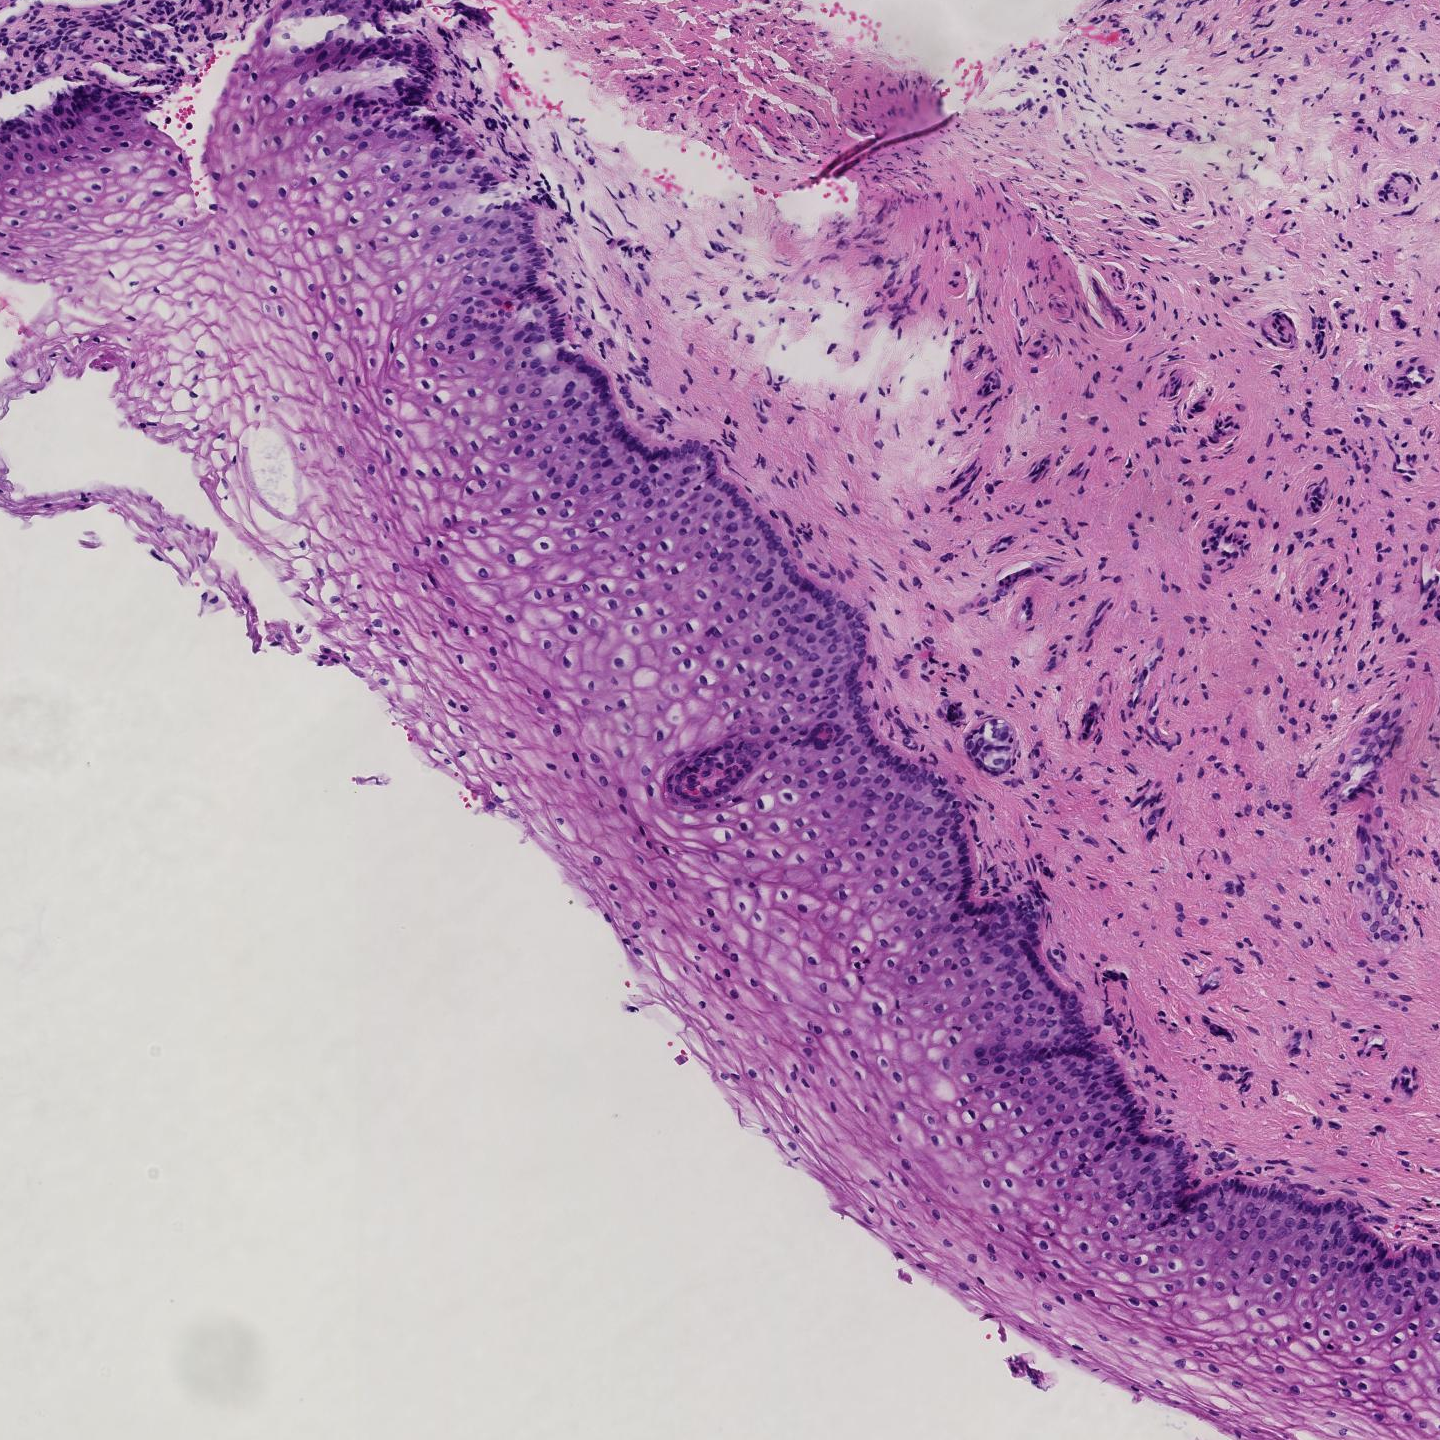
Biopsy of the uterine cervix.
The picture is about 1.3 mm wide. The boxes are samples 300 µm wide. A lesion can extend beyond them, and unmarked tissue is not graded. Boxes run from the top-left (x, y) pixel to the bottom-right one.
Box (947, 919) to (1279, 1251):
Benign (normal or subnormal).
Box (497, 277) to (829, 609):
Benign (normal or subnormal).